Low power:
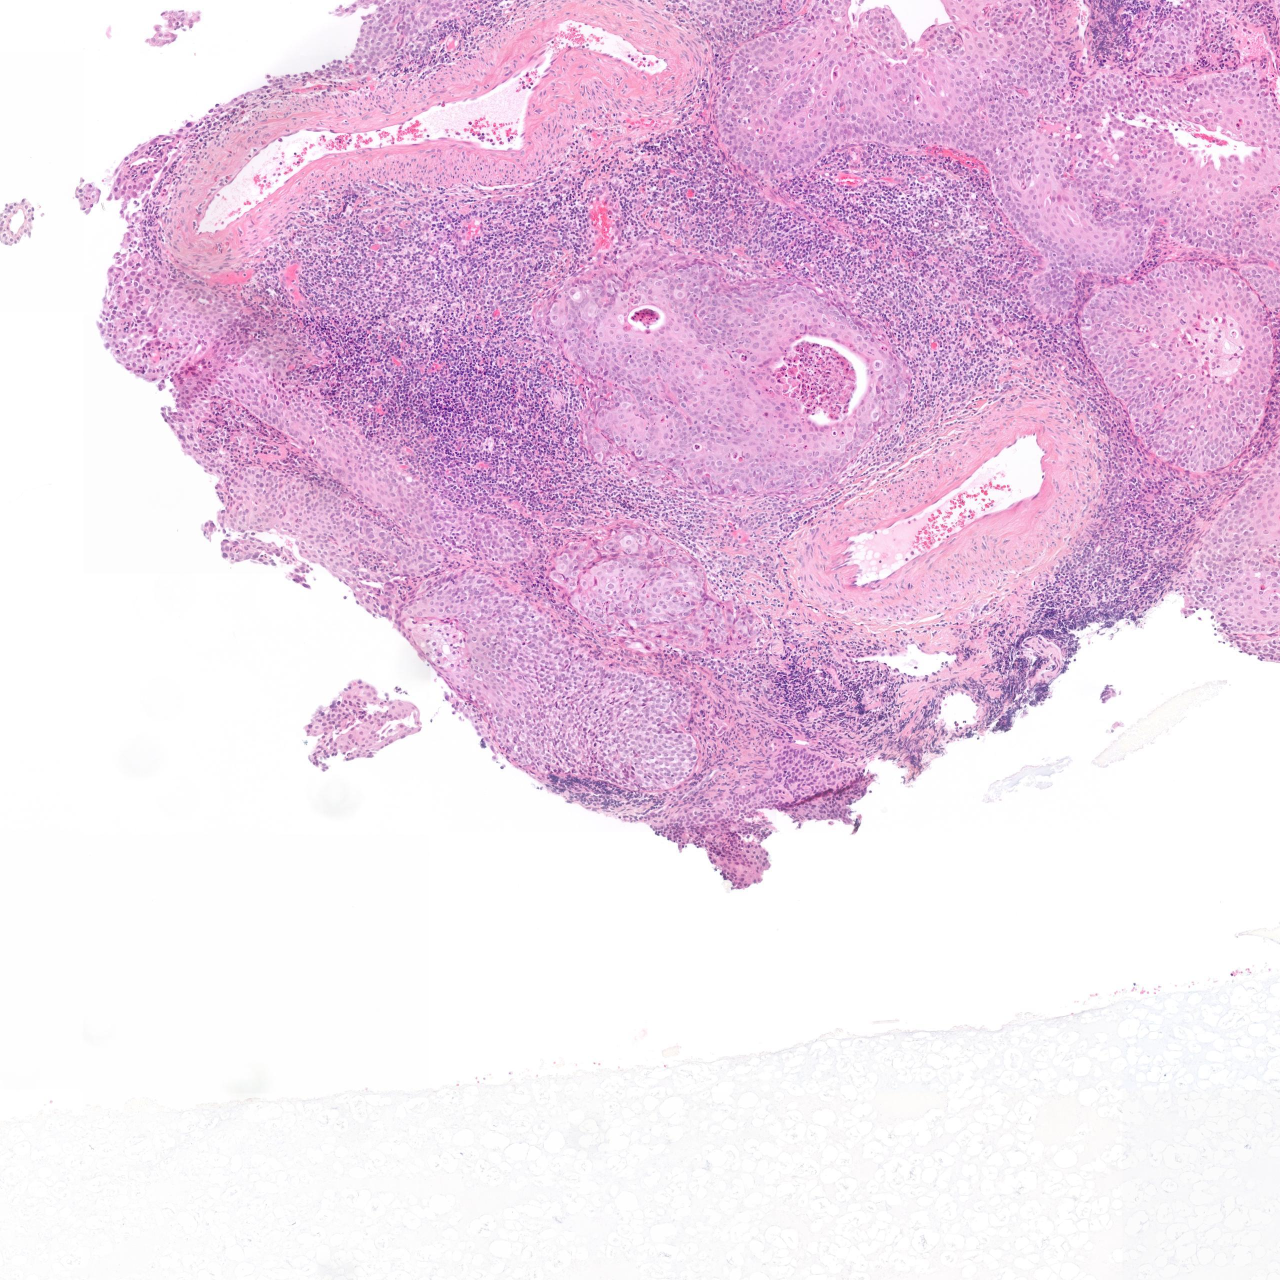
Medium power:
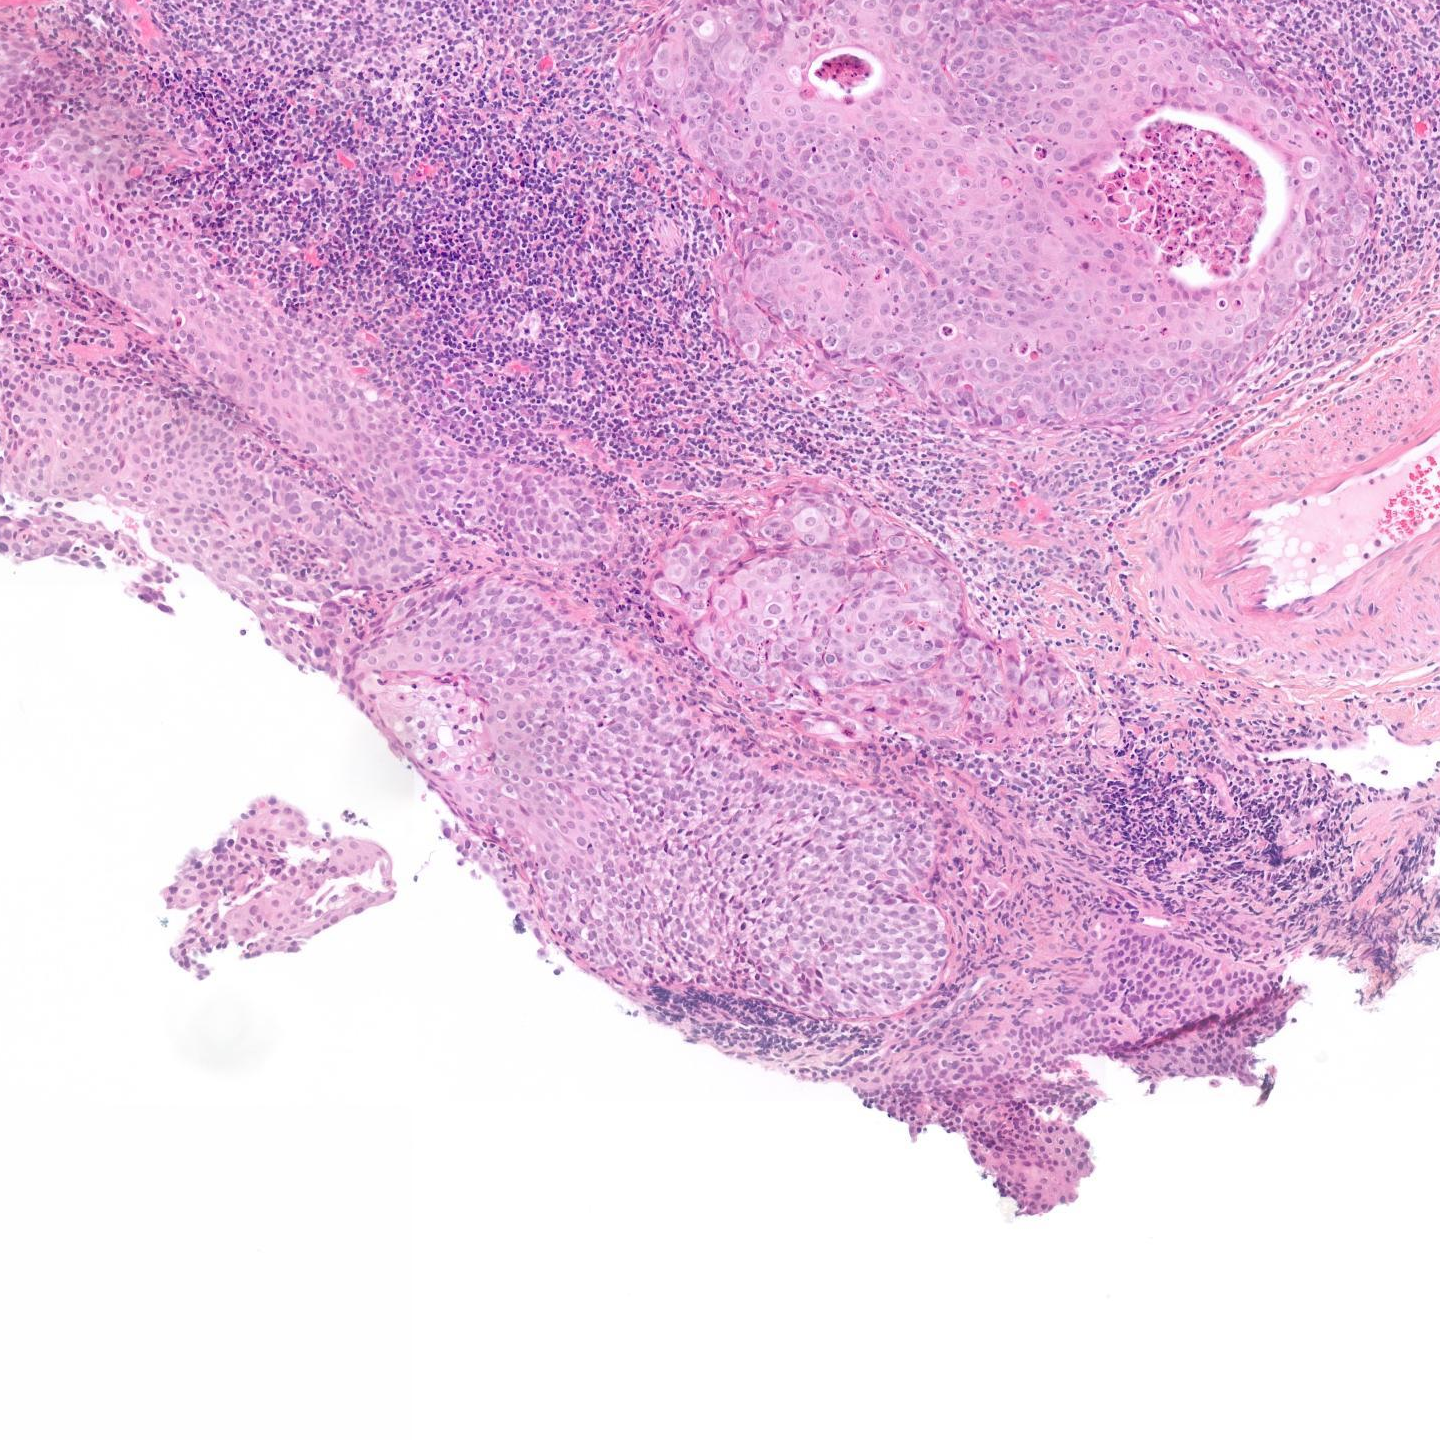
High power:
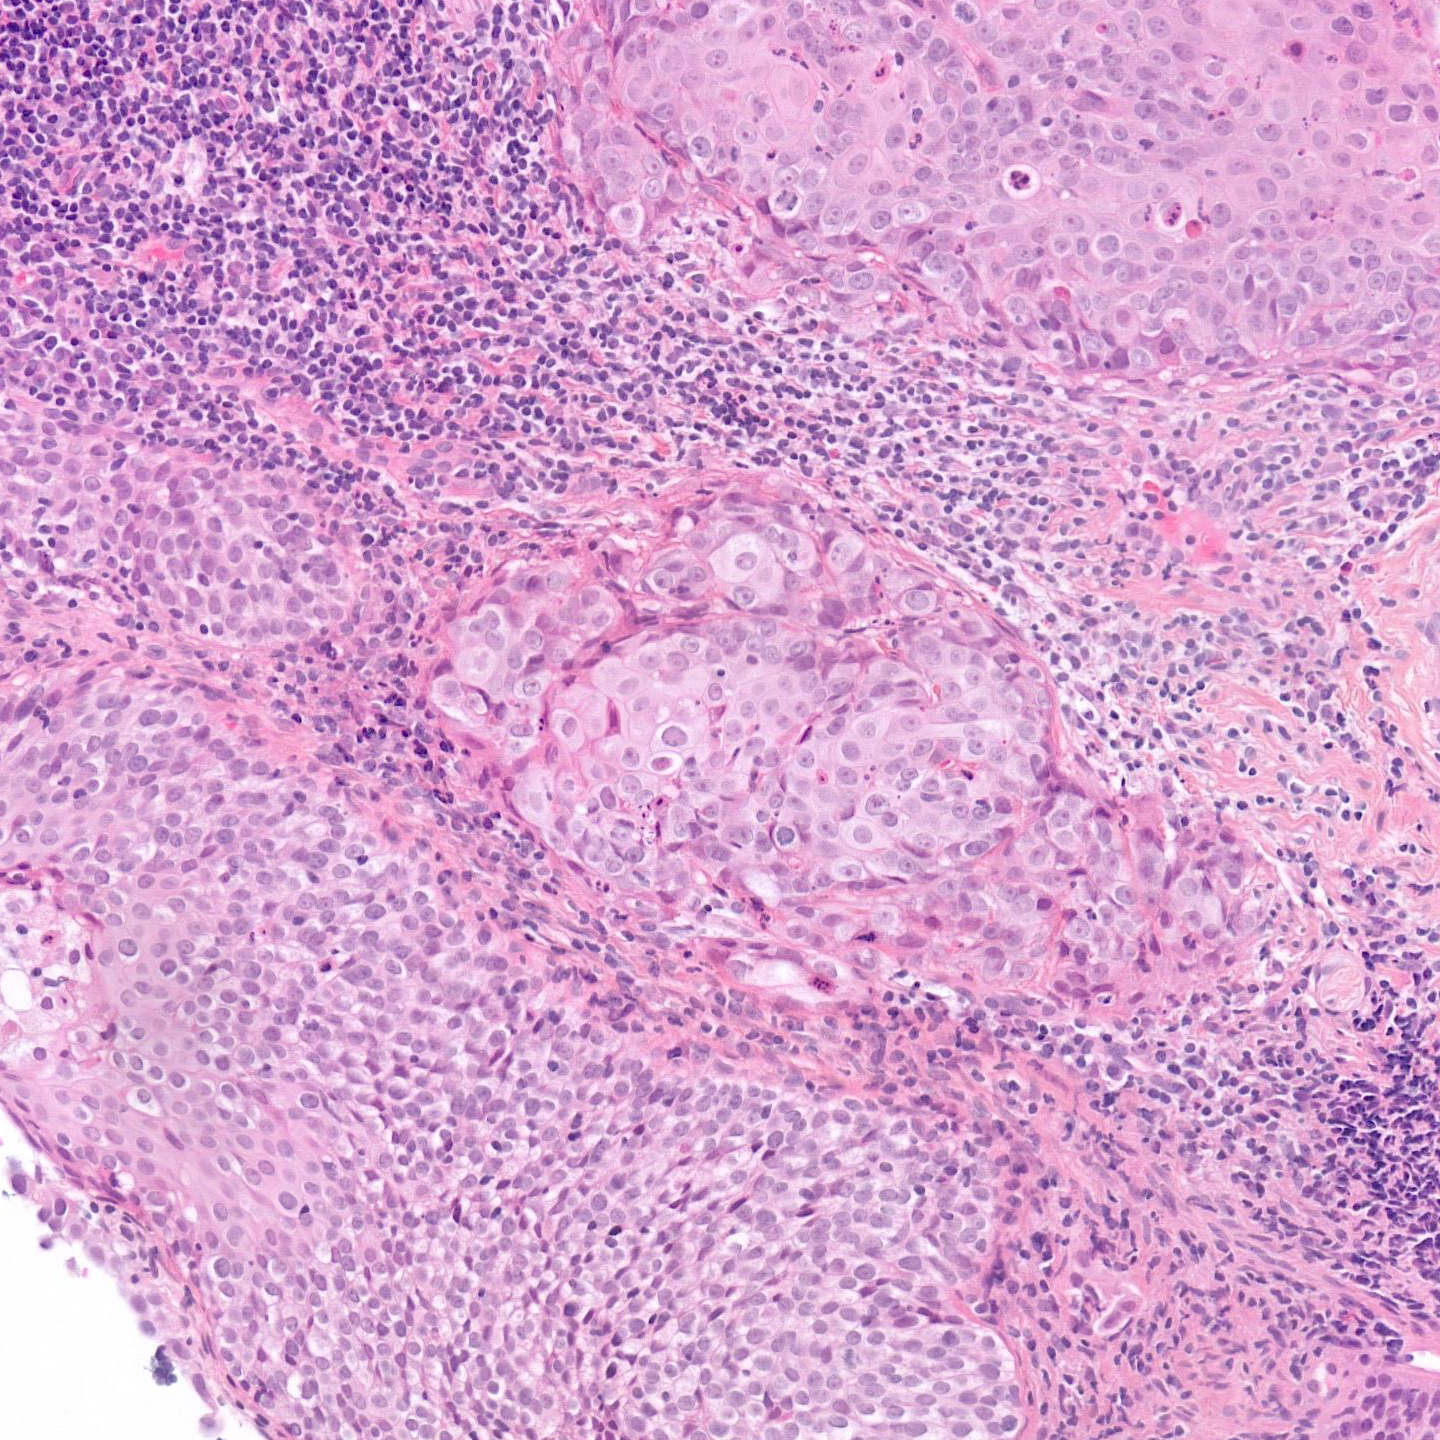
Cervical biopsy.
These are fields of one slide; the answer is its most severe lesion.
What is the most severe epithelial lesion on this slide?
Invasive squamous carcinoma.